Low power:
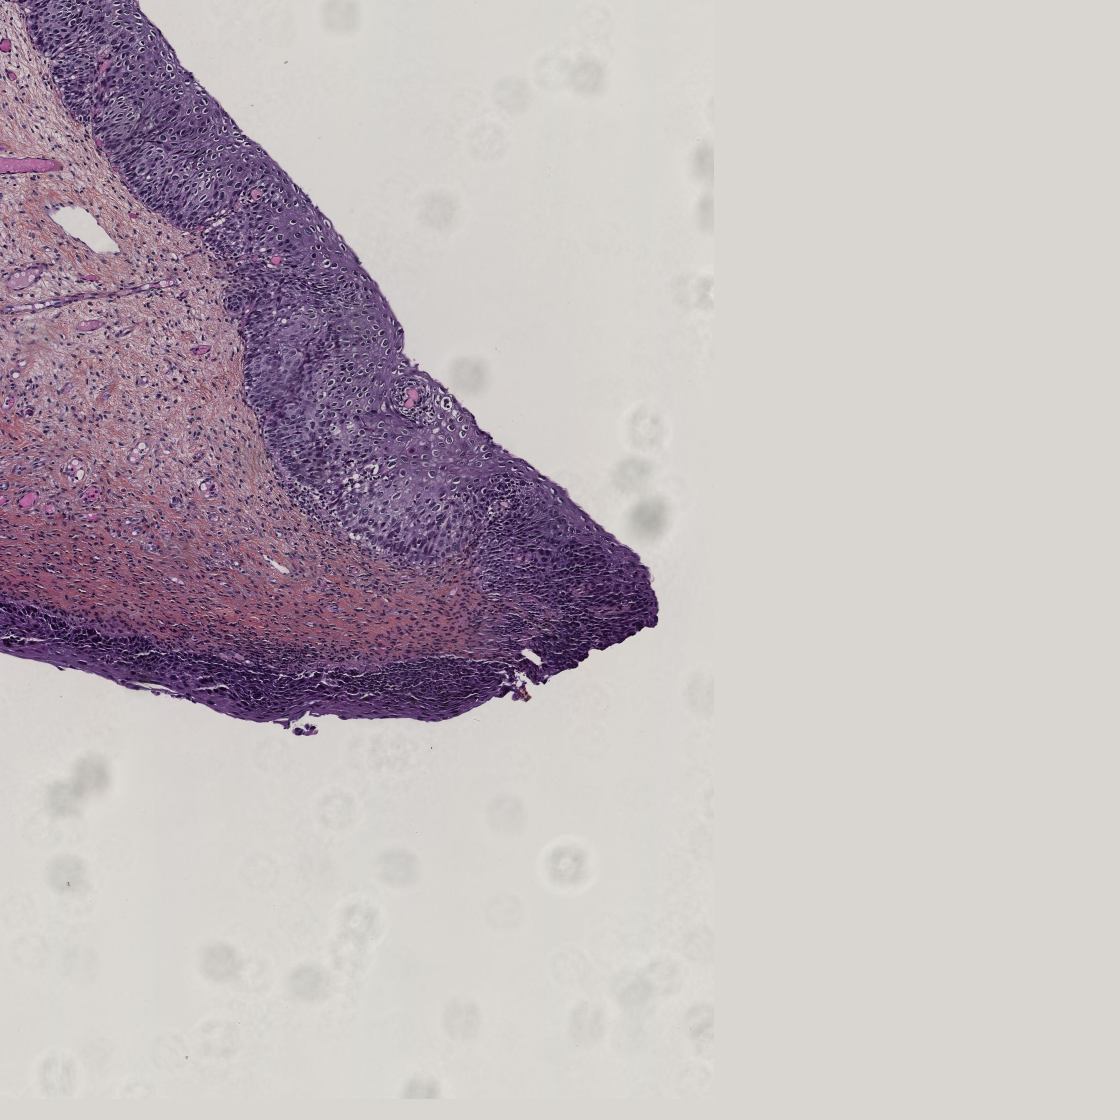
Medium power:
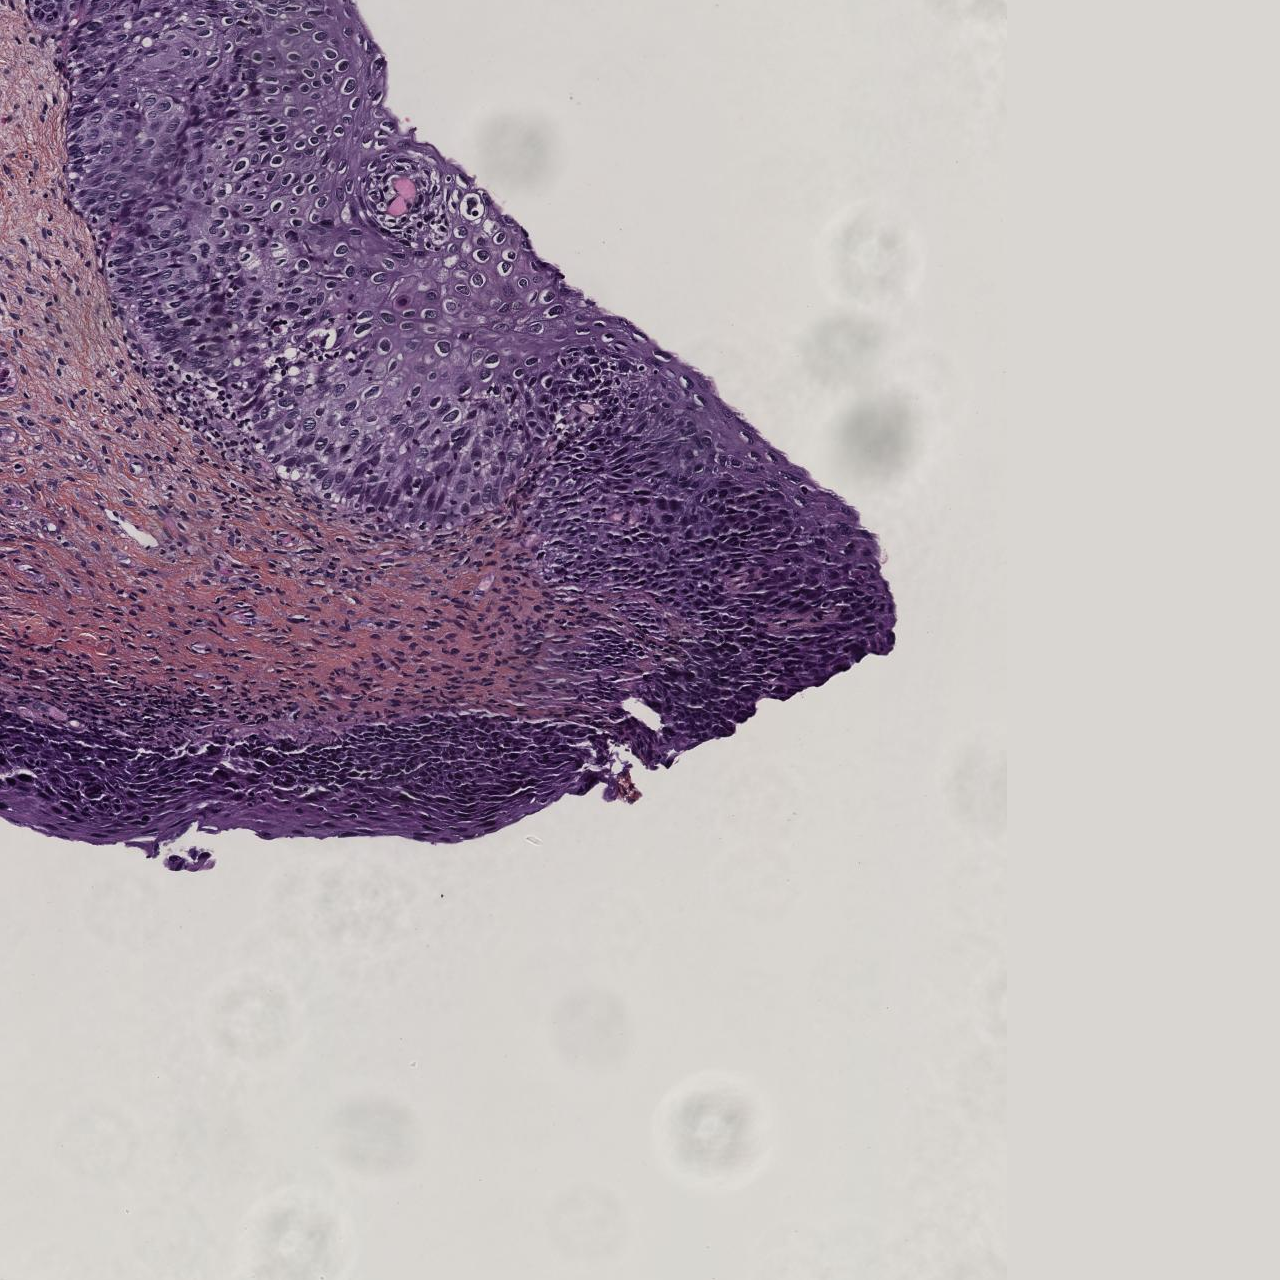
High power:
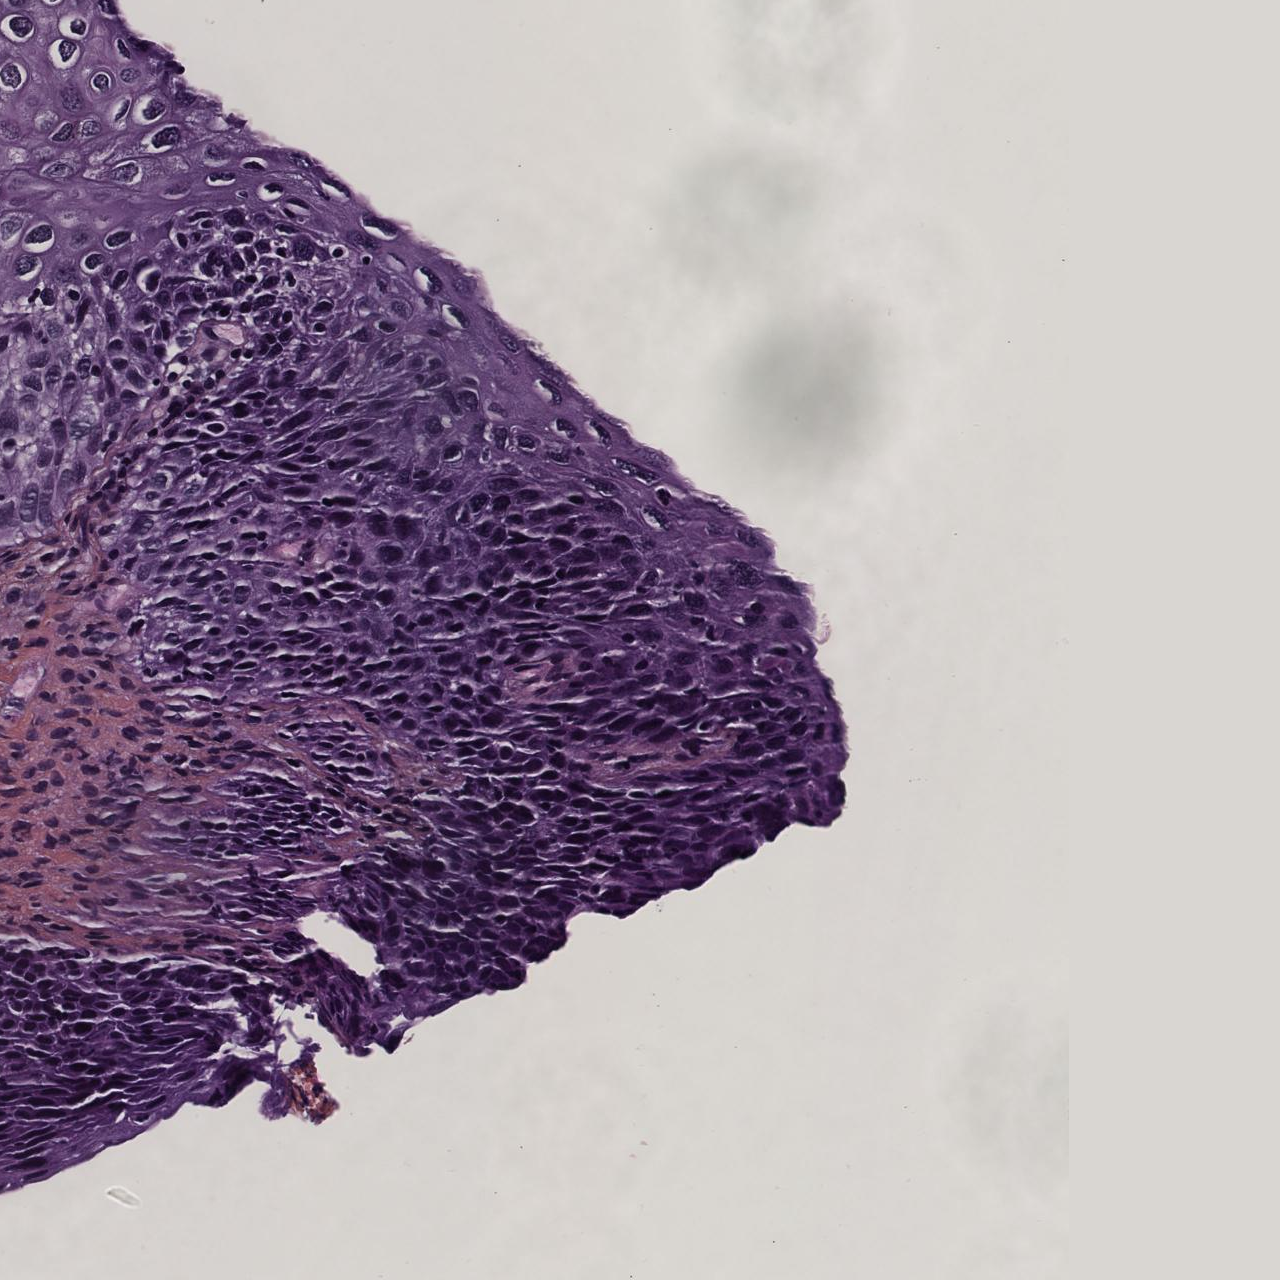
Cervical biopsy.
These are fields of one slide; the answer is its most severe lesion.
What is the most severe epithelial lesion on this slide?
Slide grade: HSIL (high-grade squamous intraepithelial lesion).